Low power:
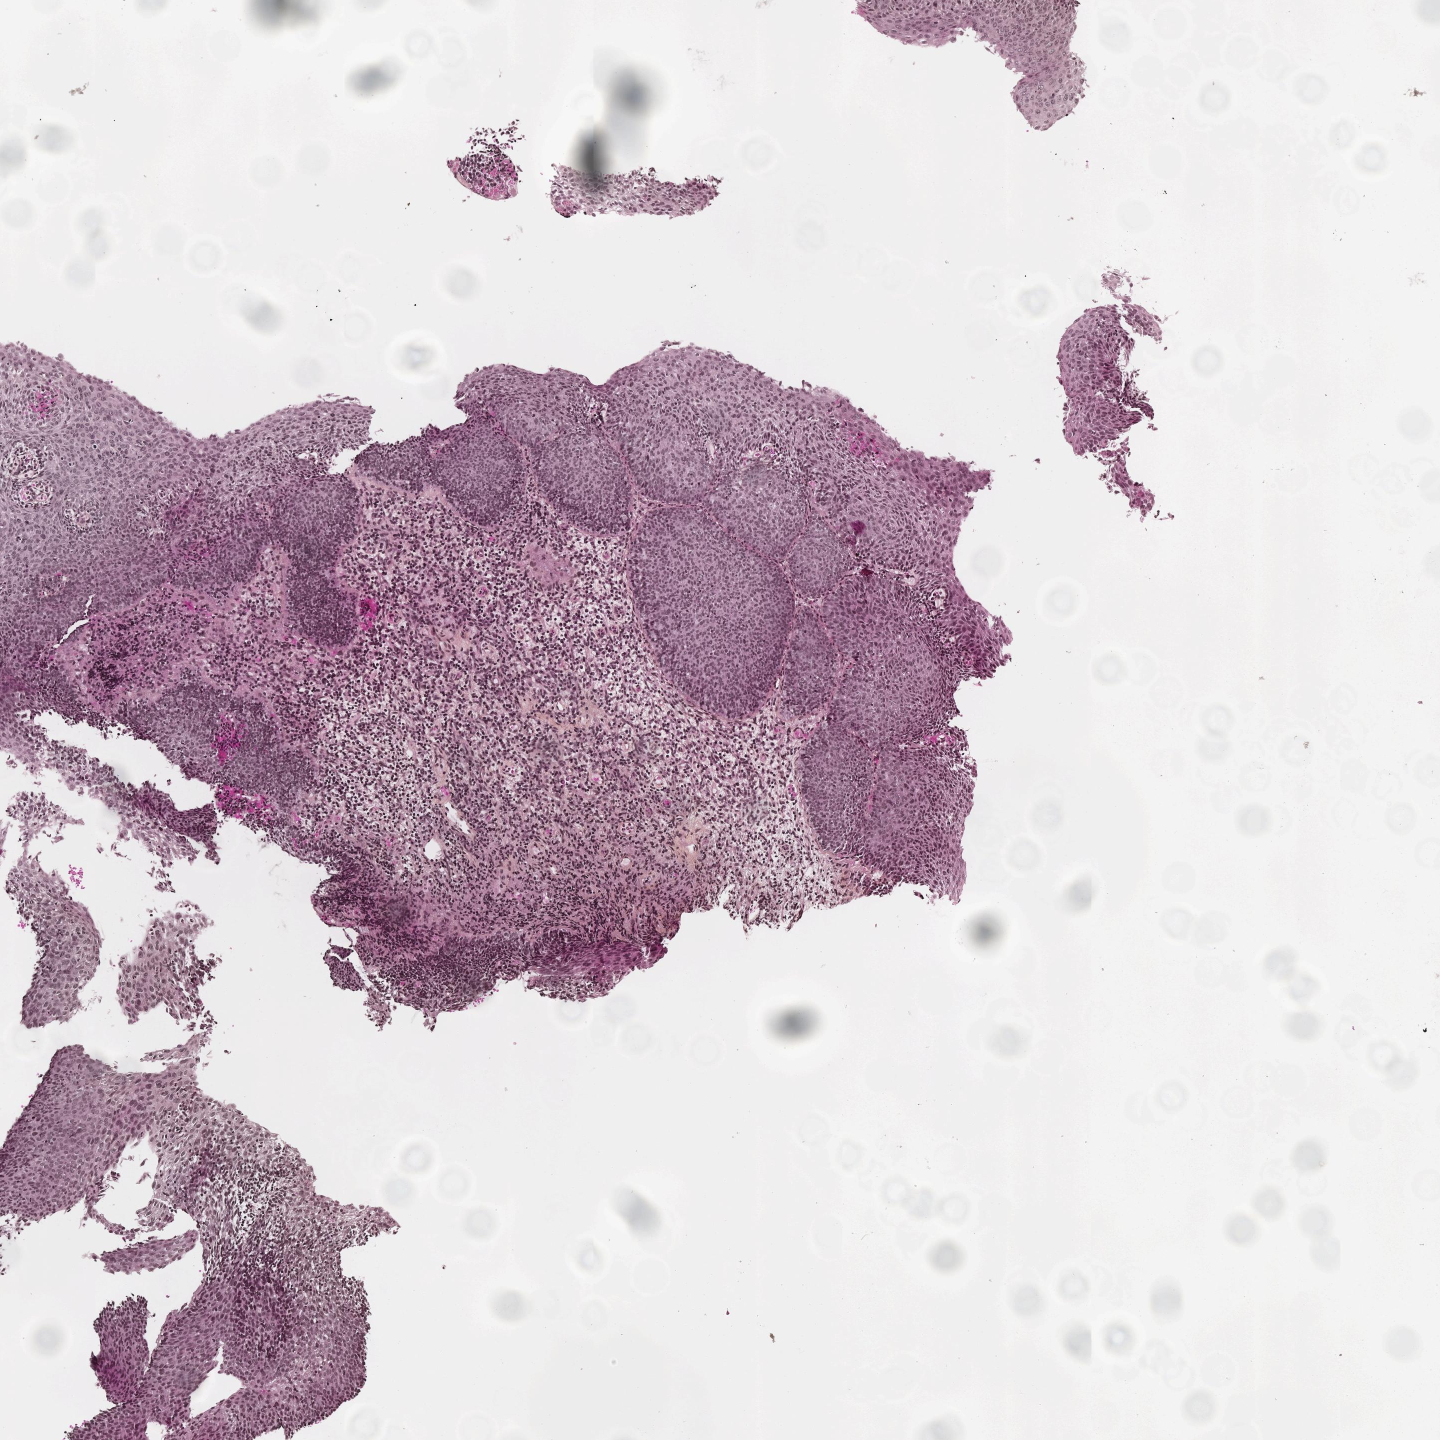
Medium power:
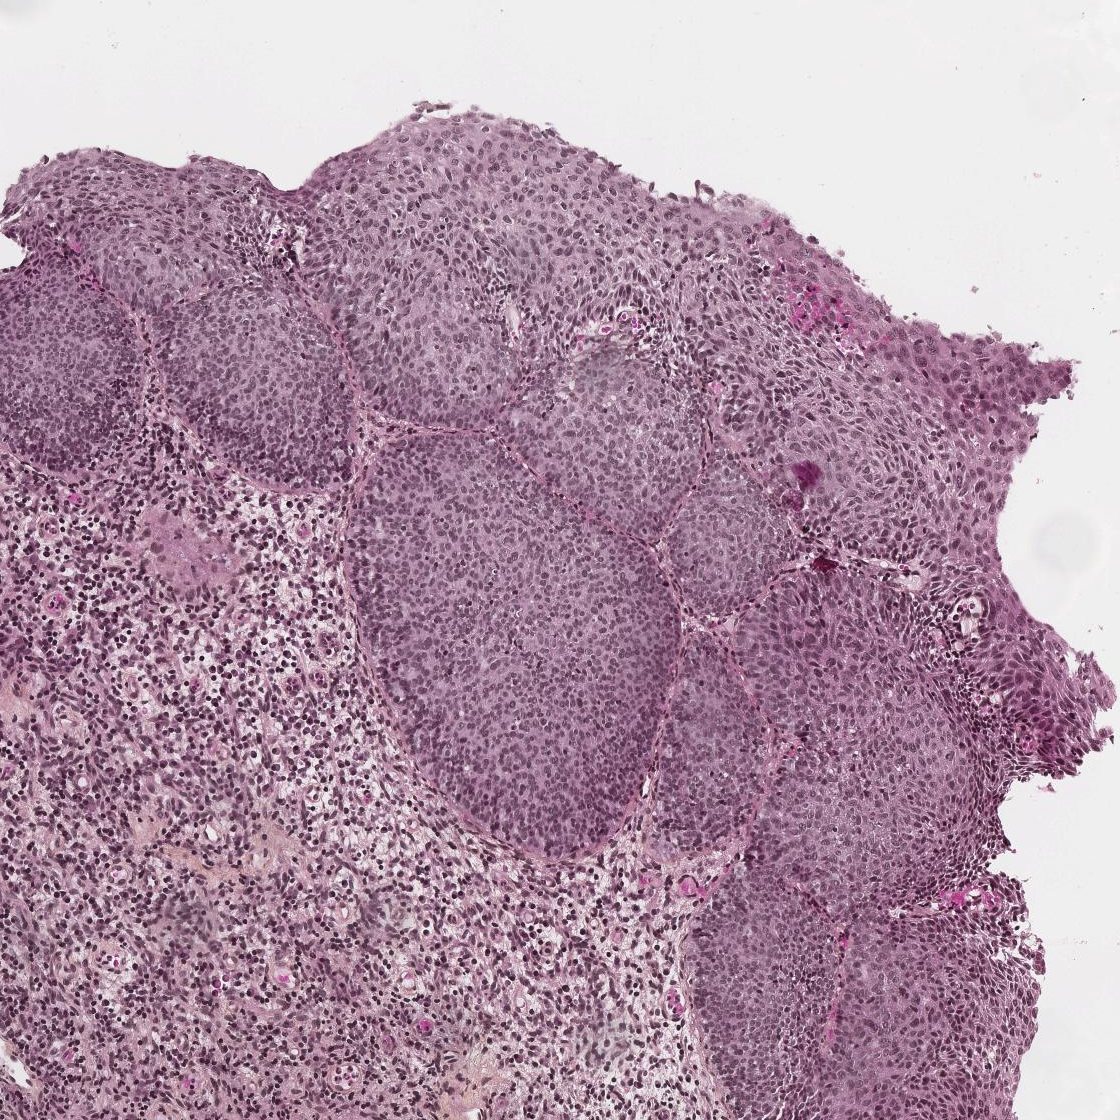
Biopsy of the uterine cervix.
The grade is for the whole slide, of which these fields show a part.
Most severe finding on the slide: HSIL (high-grade squamous intraepithelial lesion).